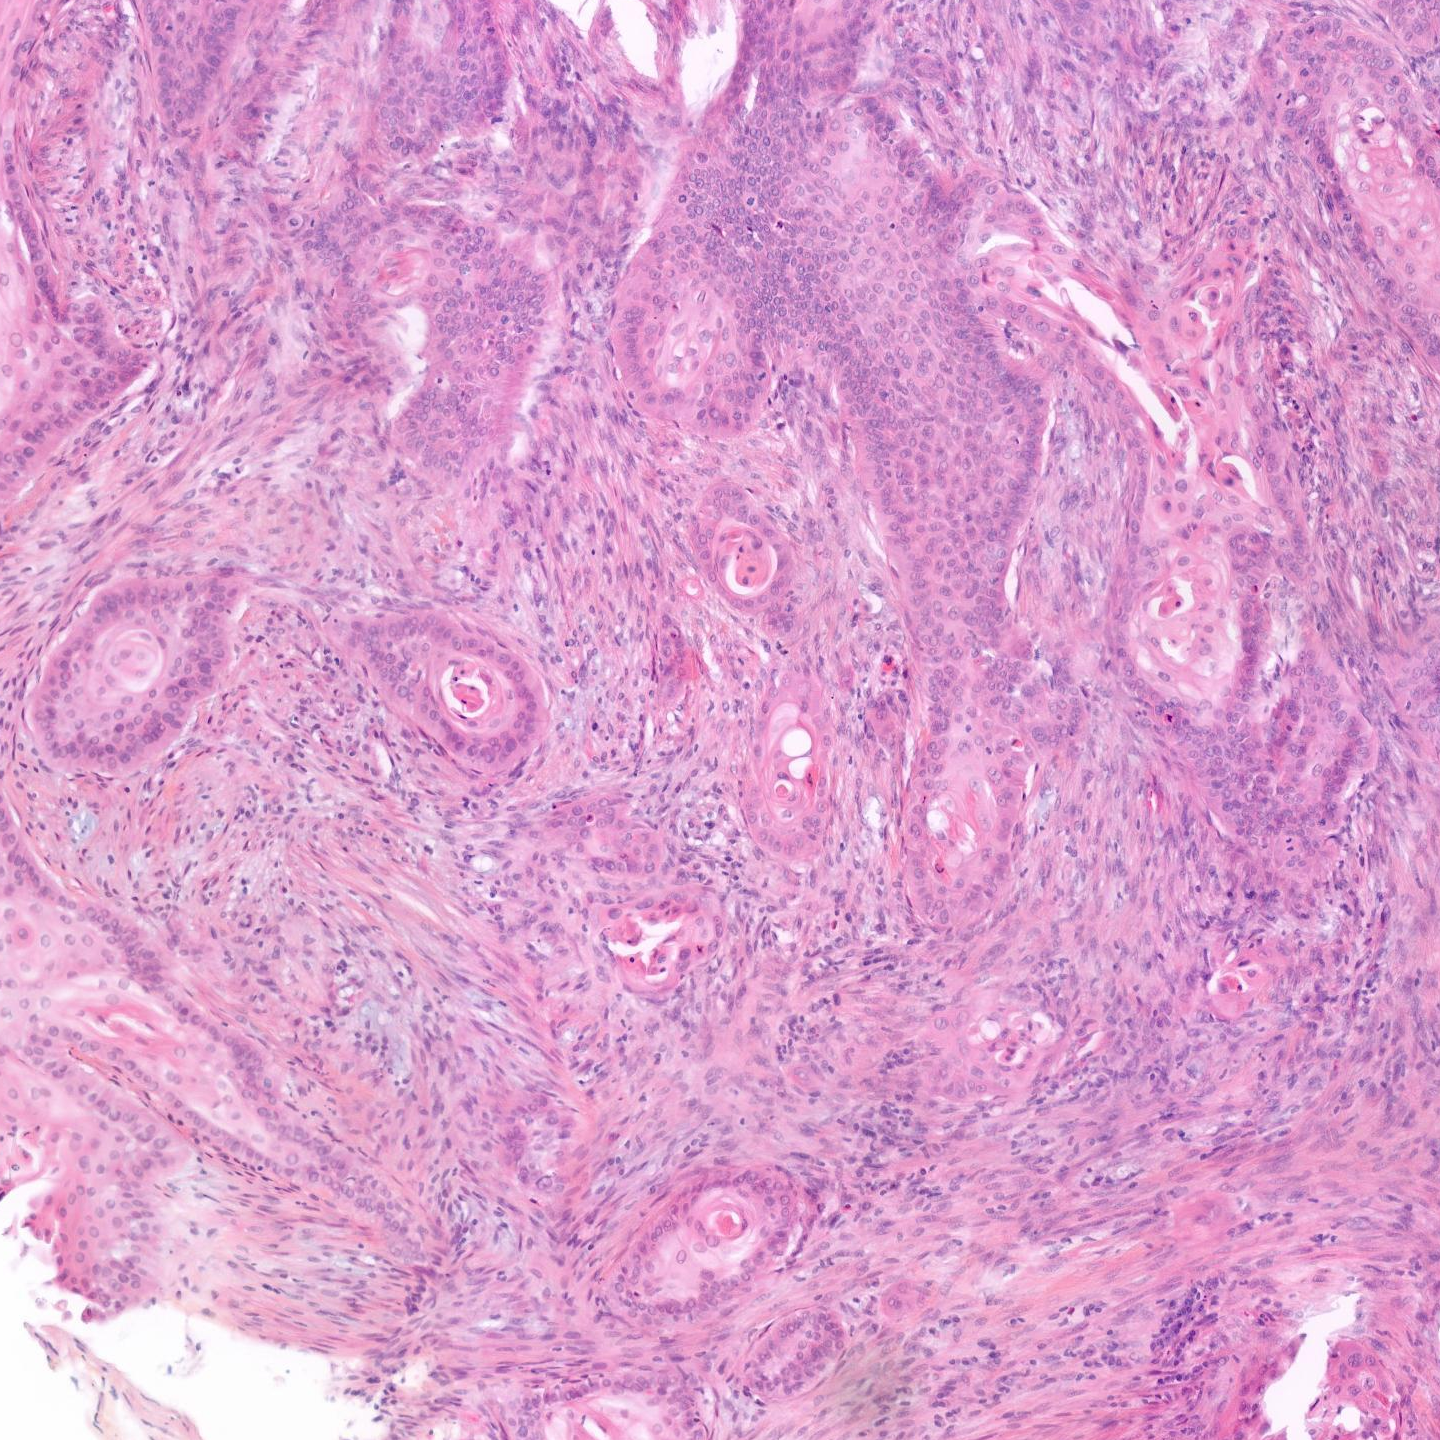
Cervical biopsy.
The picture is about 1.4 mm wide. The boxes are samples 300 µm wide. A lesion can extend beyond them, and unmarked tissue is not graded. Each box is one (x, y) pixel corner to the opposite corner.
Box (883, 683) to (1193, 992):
Invasive cancer (squamous carcinoma).